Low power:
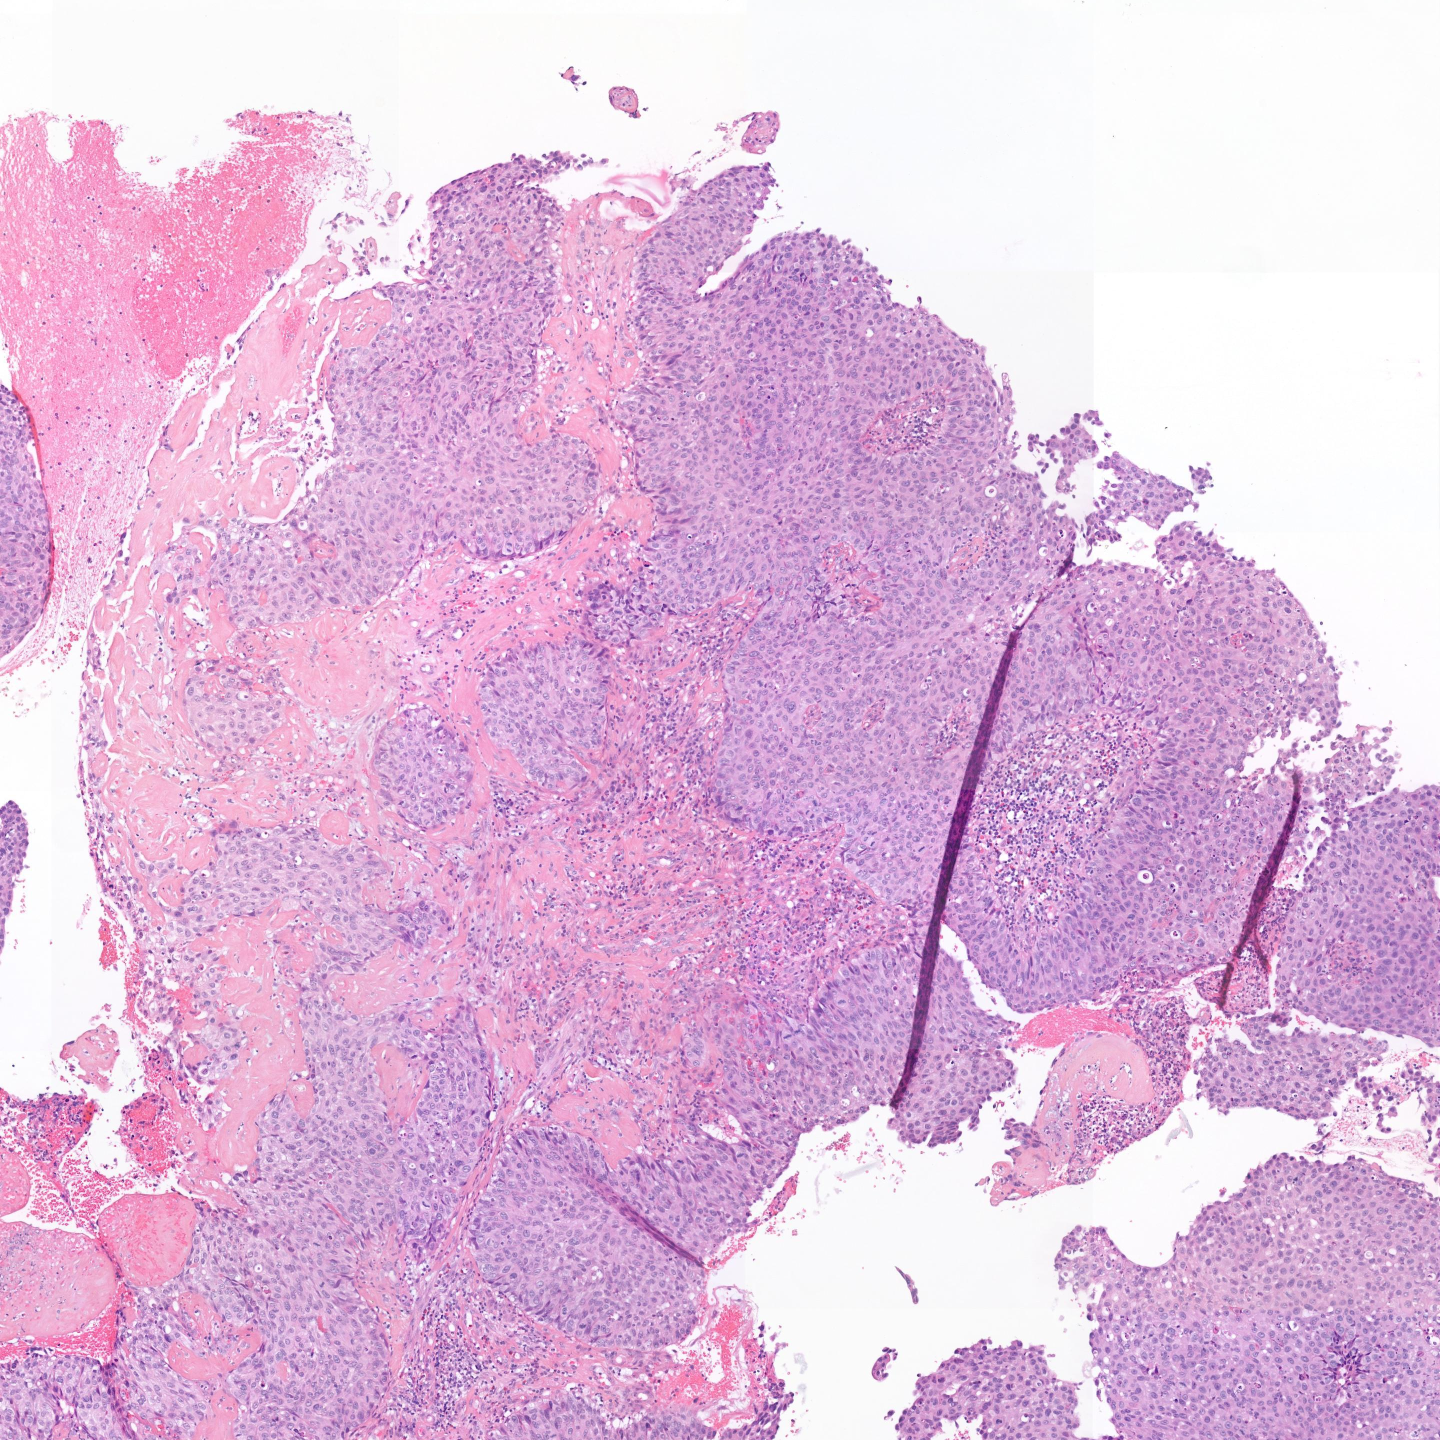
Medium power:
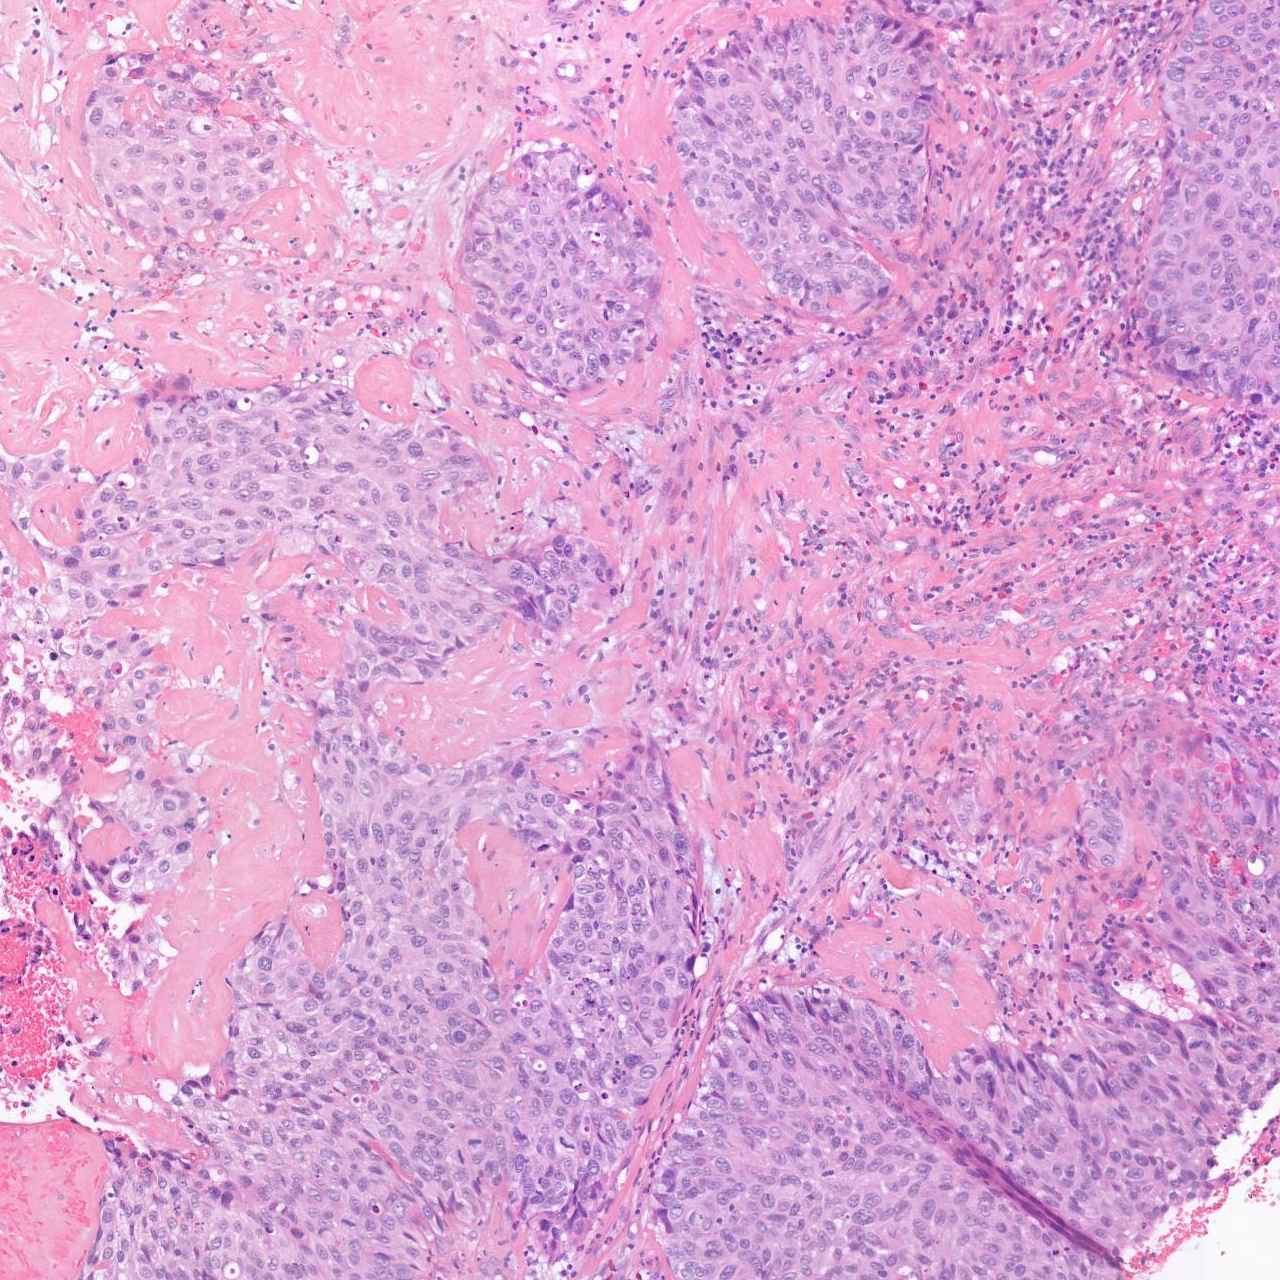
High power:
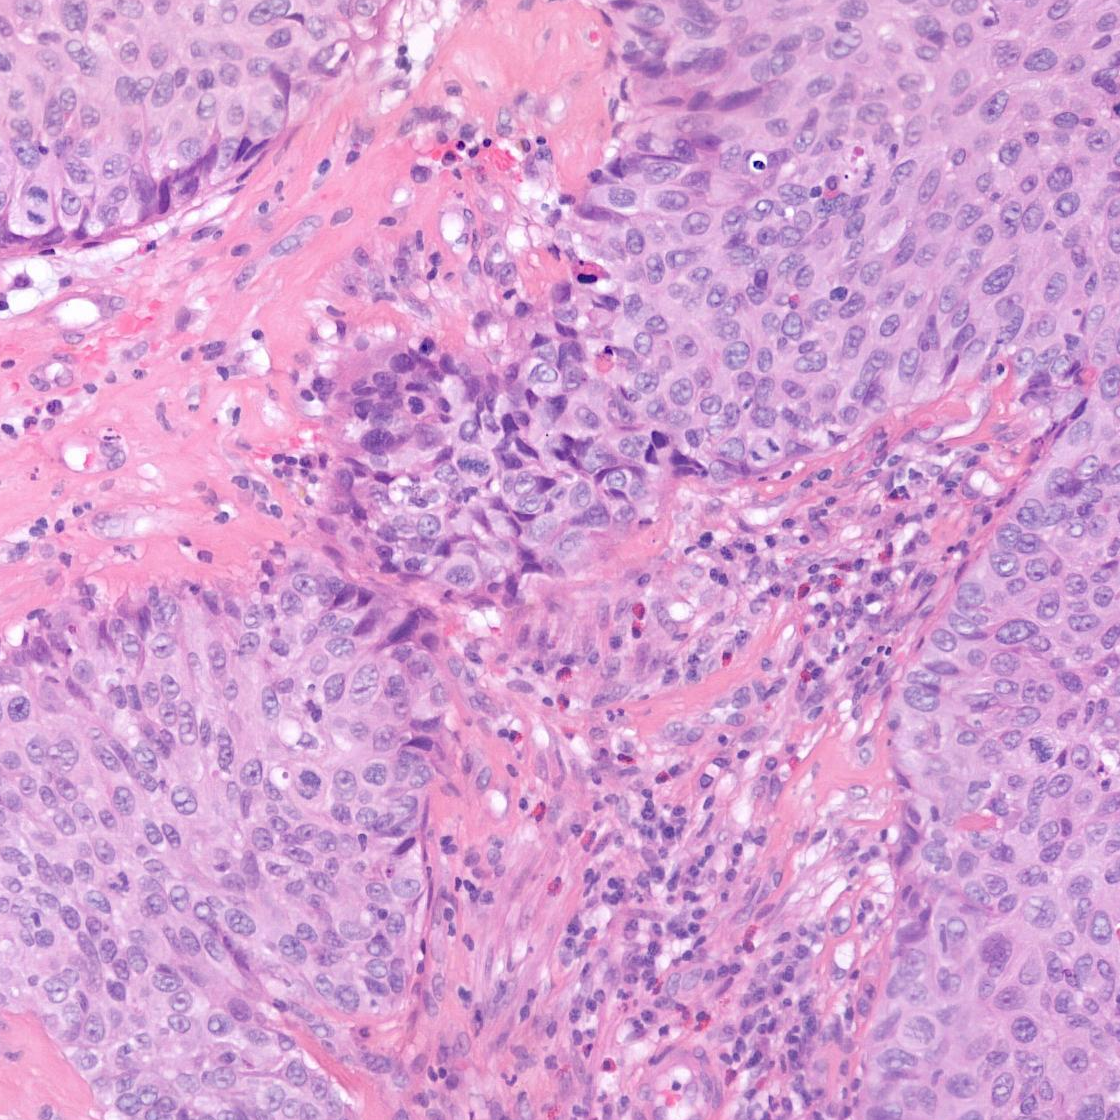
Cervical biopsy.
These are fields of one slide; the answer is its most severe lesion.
Invasive squamous carcinoma.